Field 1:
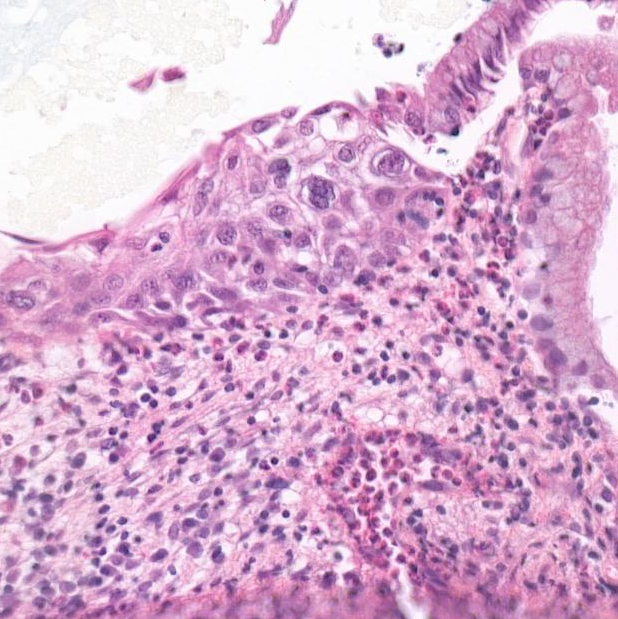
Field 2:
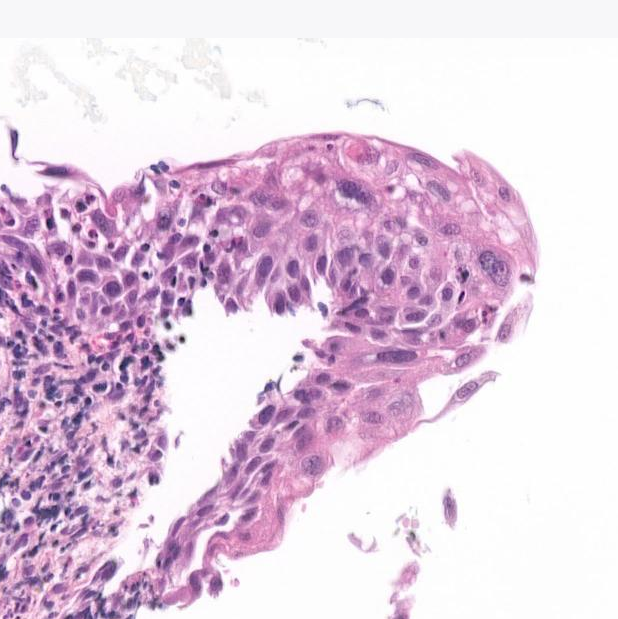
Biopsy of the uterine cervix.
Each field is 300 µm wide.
Field 1: low-grade squamous intraepithelial lesion.
Field 2: low-grade squamous intraepithelial lesion.